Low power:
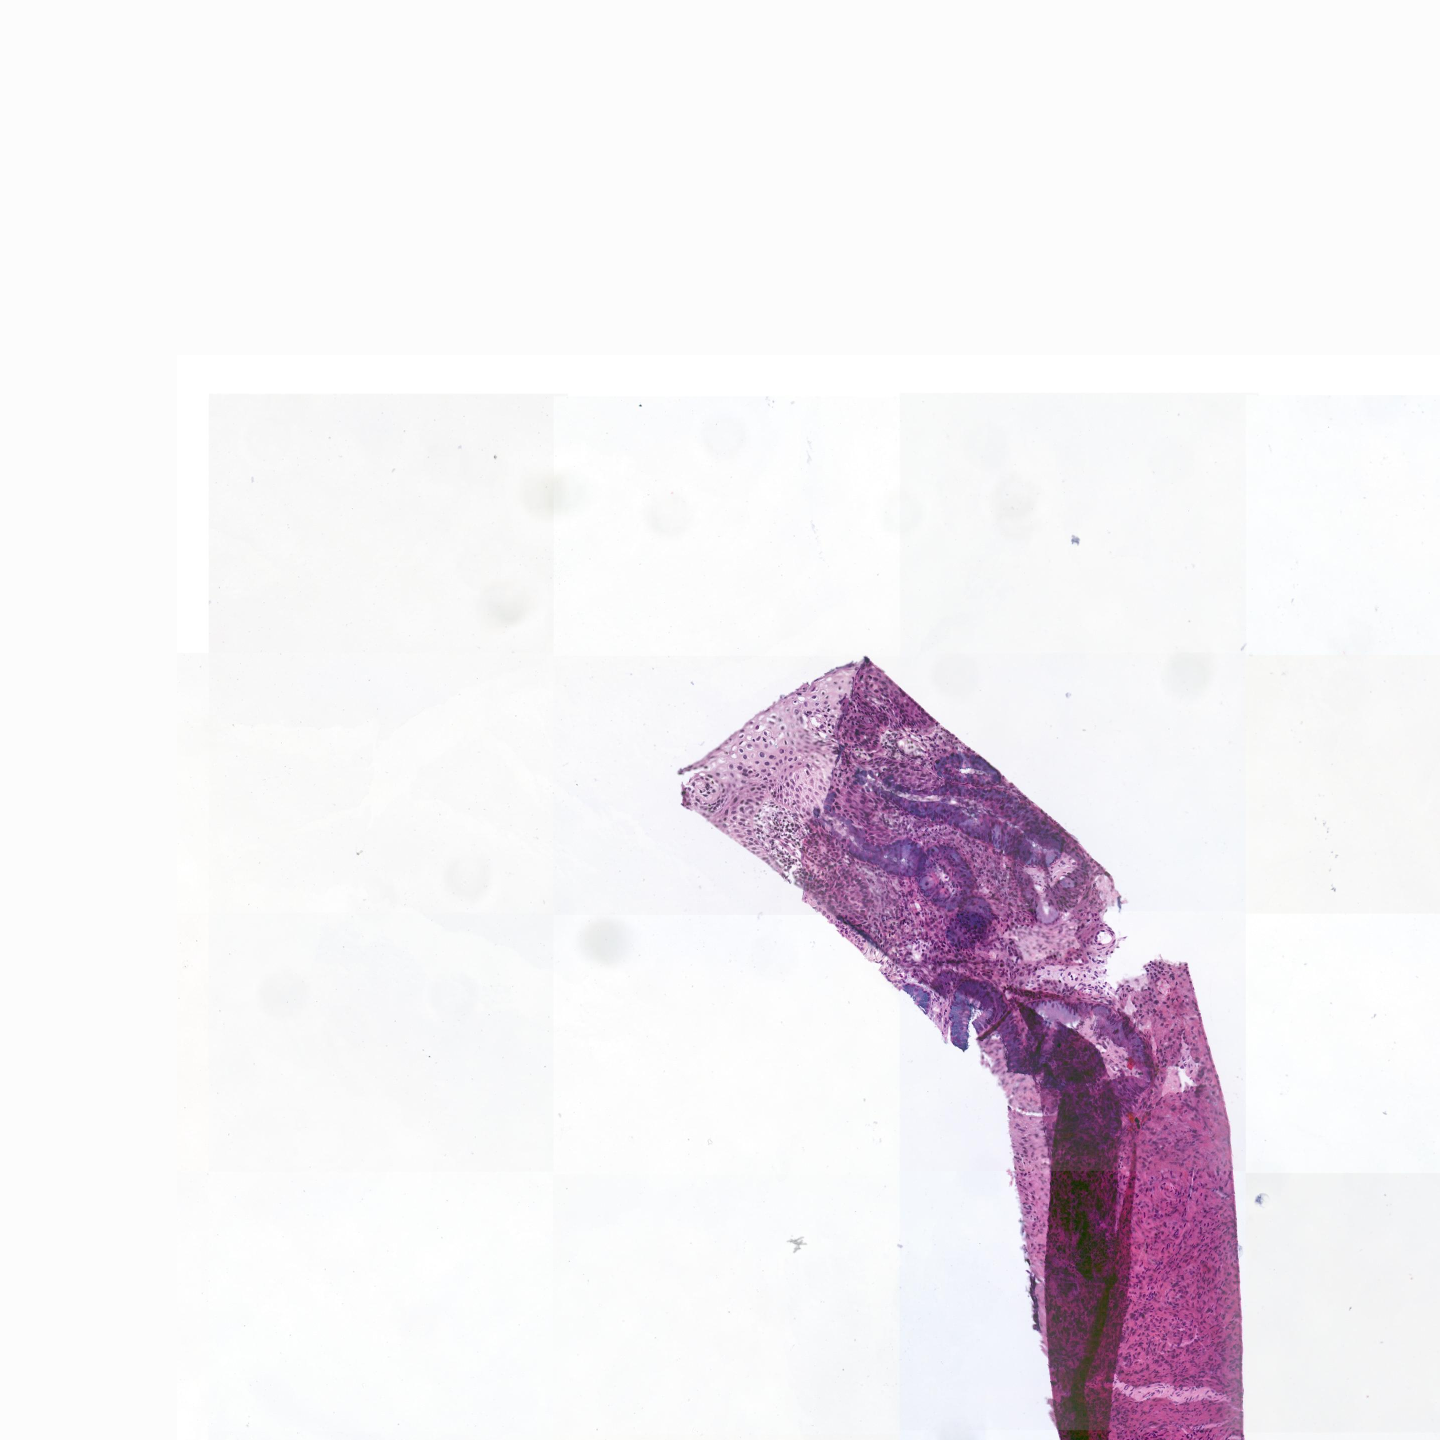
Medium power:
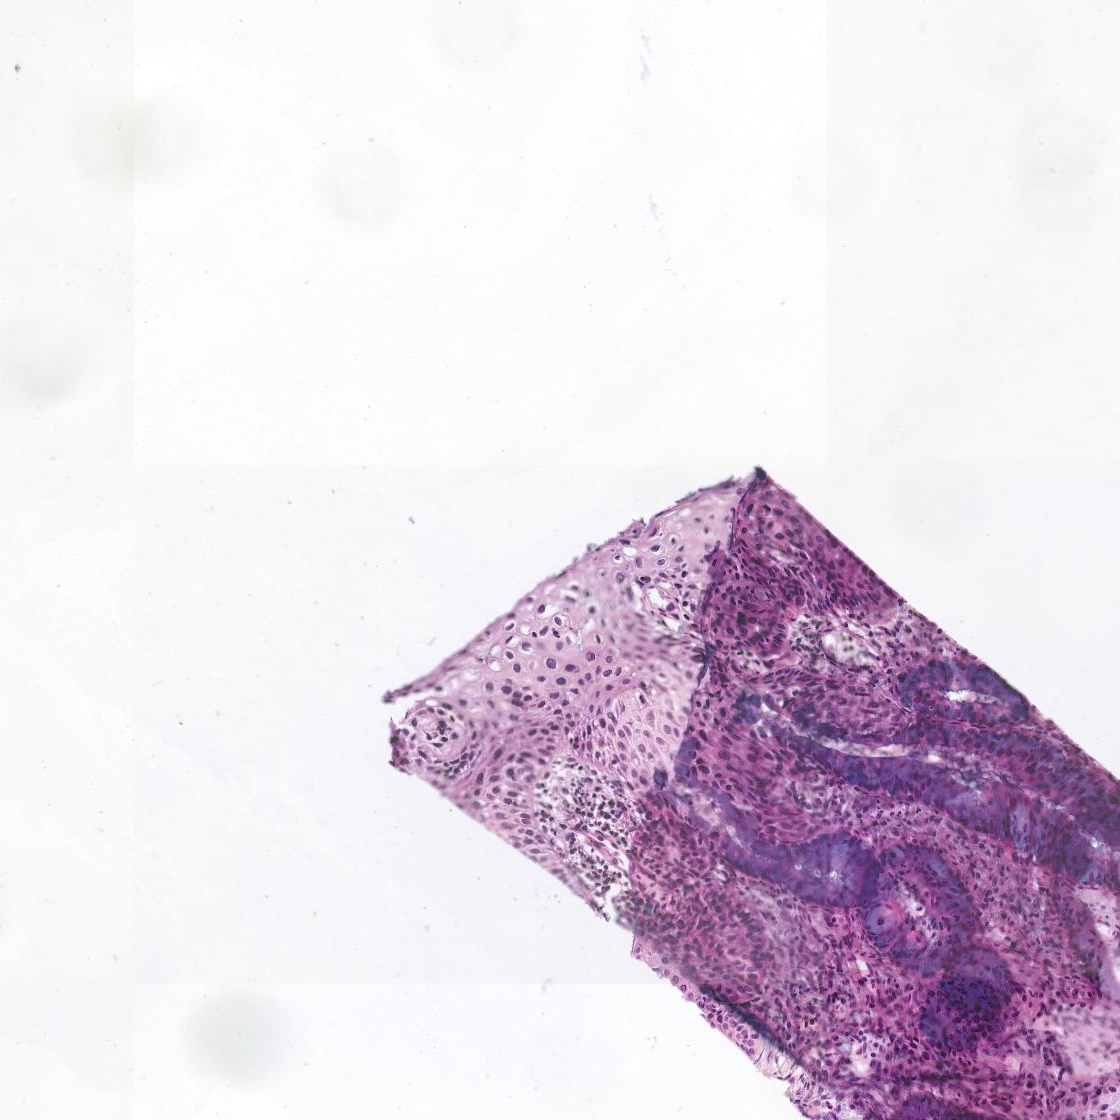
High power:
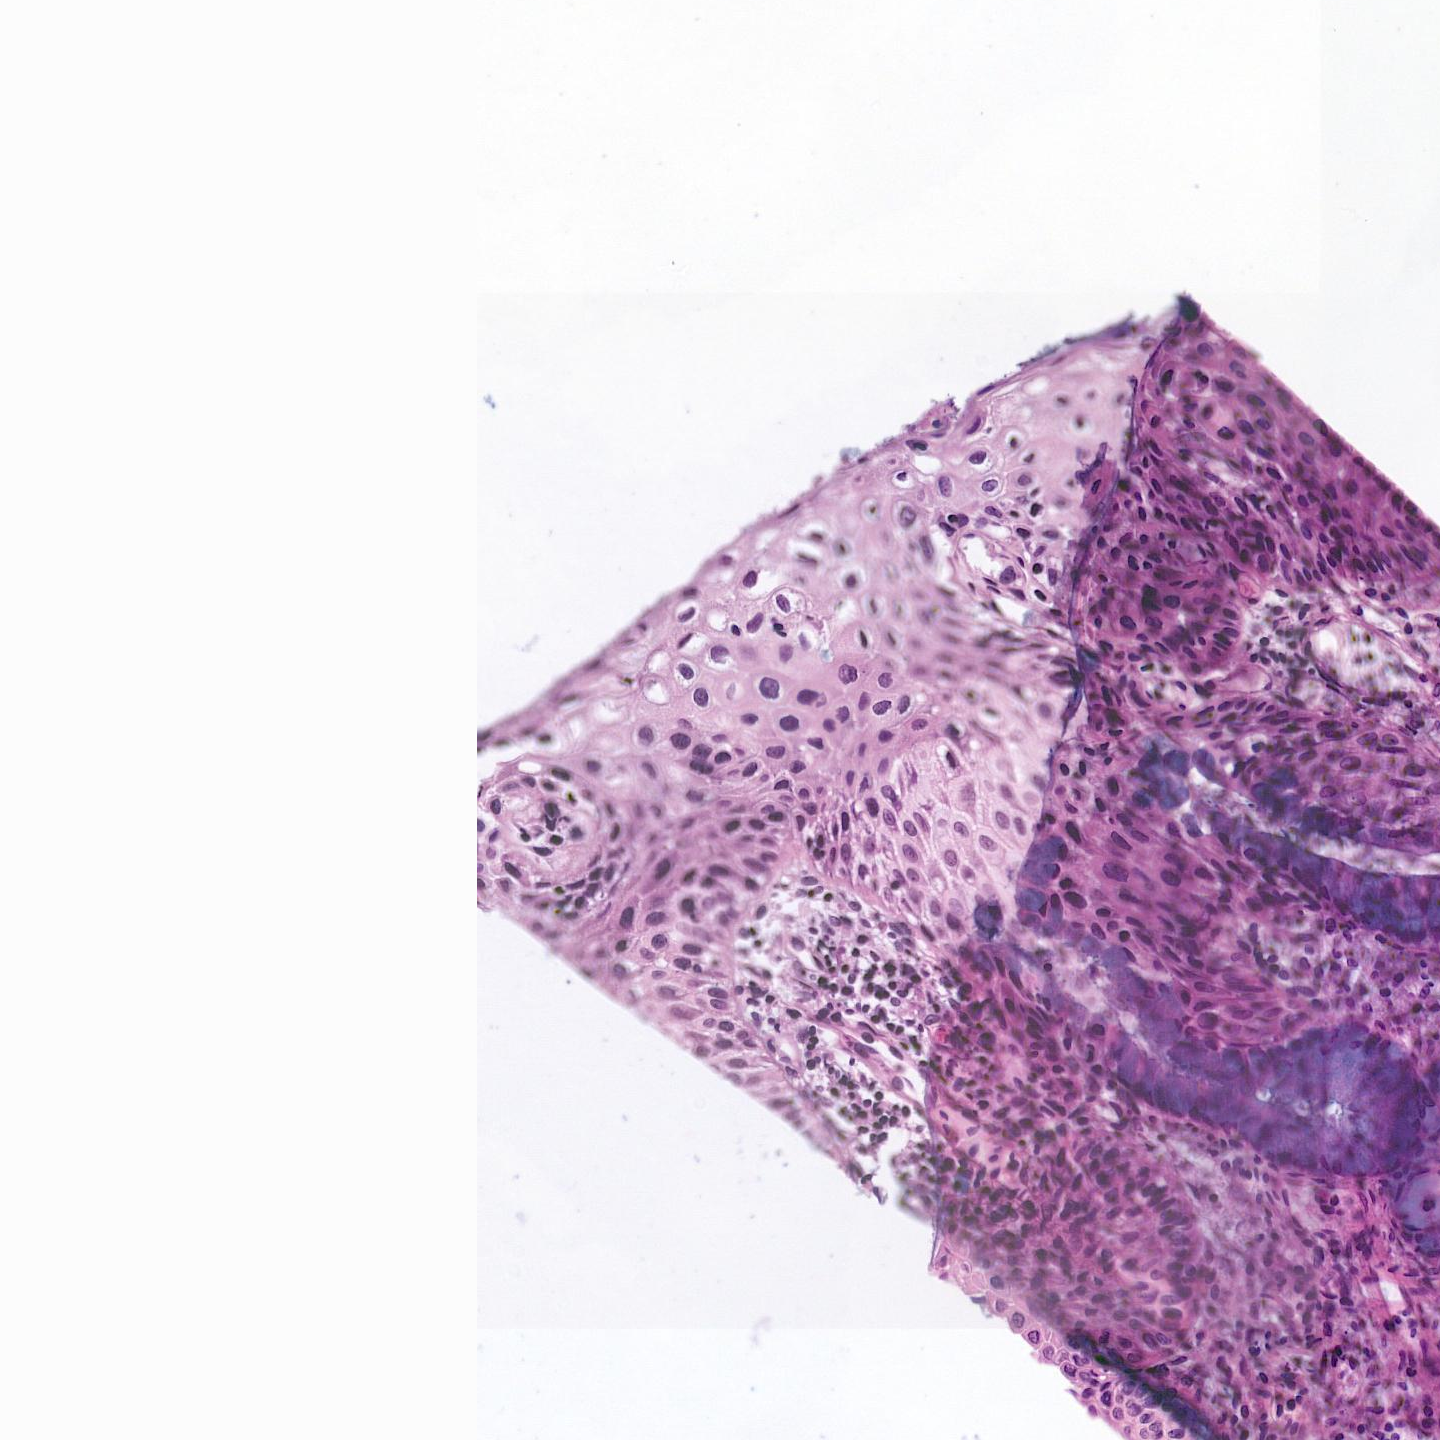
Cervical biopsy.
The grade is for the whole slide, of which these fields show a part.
Slide grade: LSIL (low-grade squamous intraepithelial lesion).